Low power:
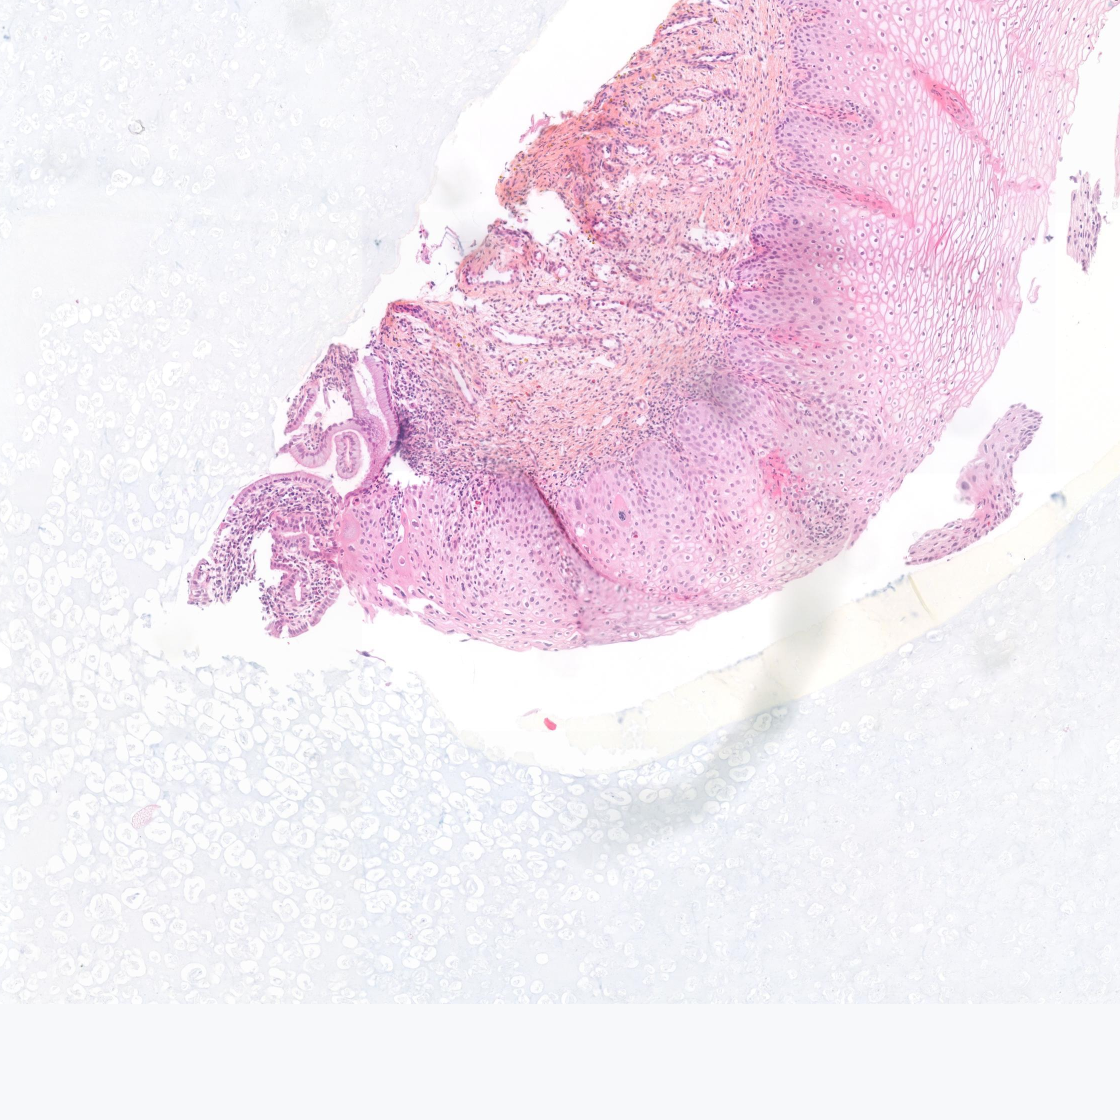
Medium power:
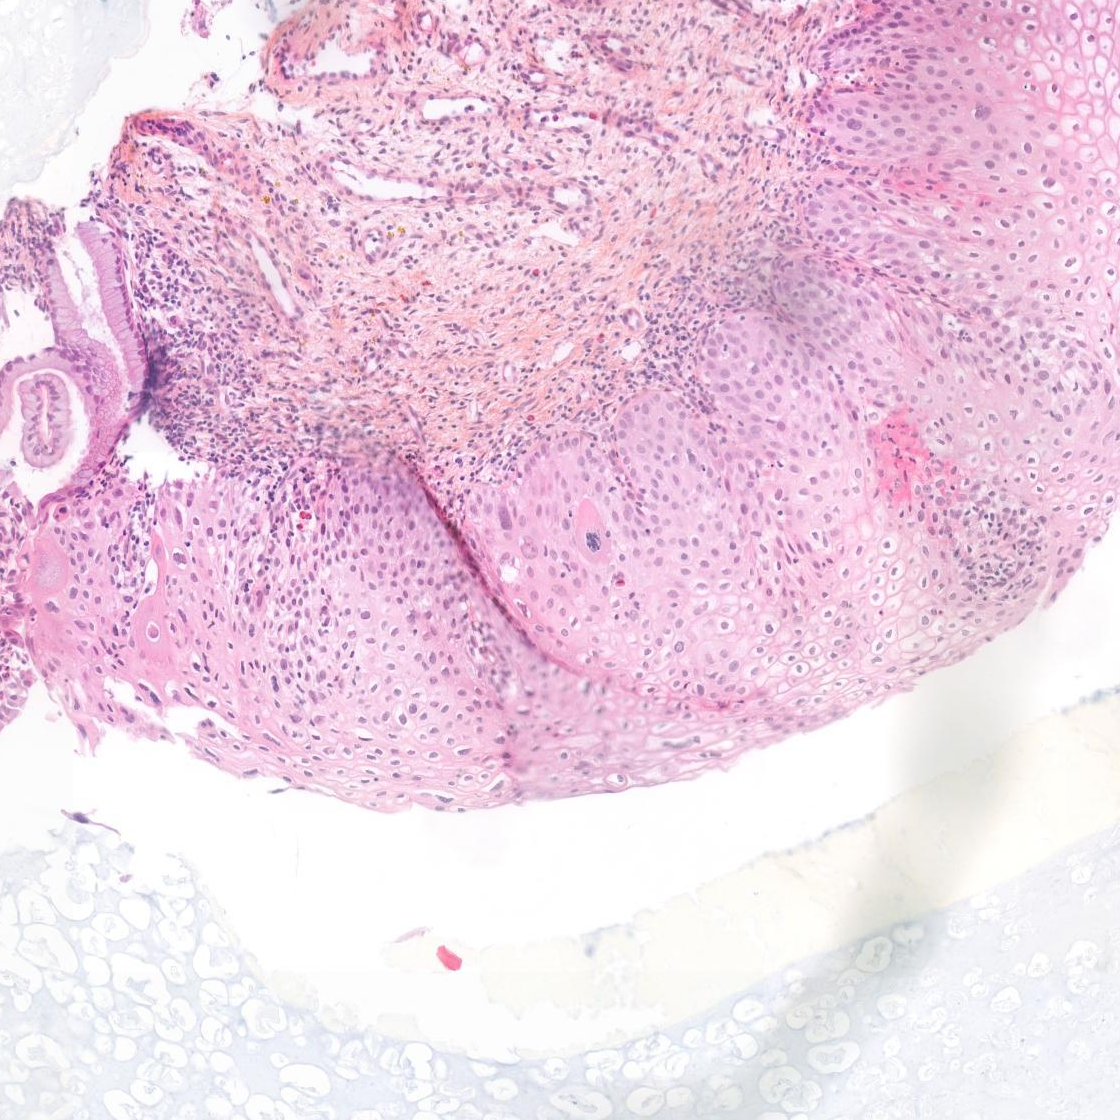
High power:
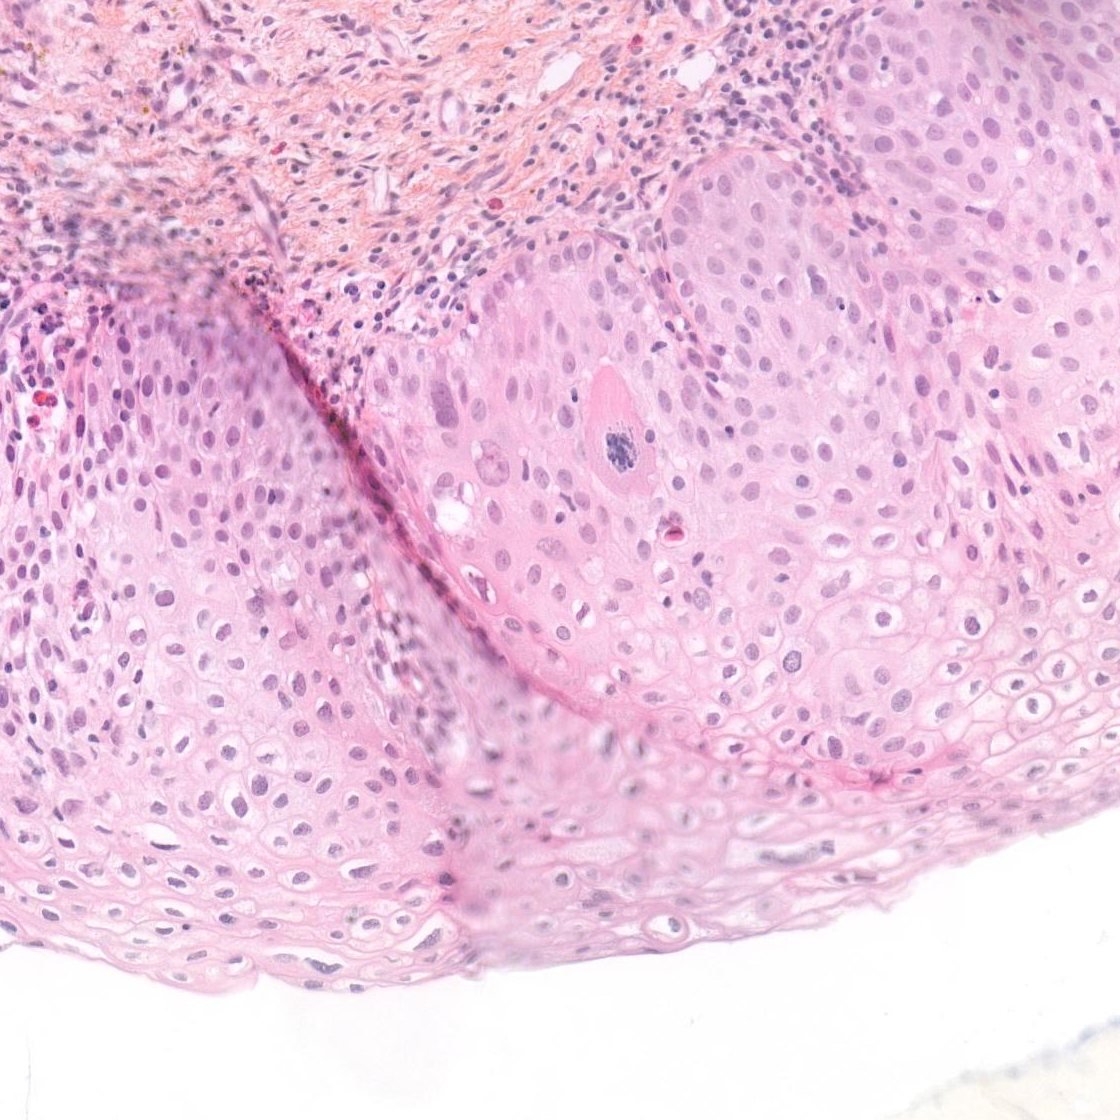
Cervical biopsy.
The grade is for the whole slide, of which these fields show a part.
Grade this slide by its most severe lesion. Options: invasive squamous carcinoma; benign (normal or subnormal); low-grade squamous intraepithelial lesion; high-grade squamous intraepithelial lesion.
Low-grade squamous intraepithelial lesion.